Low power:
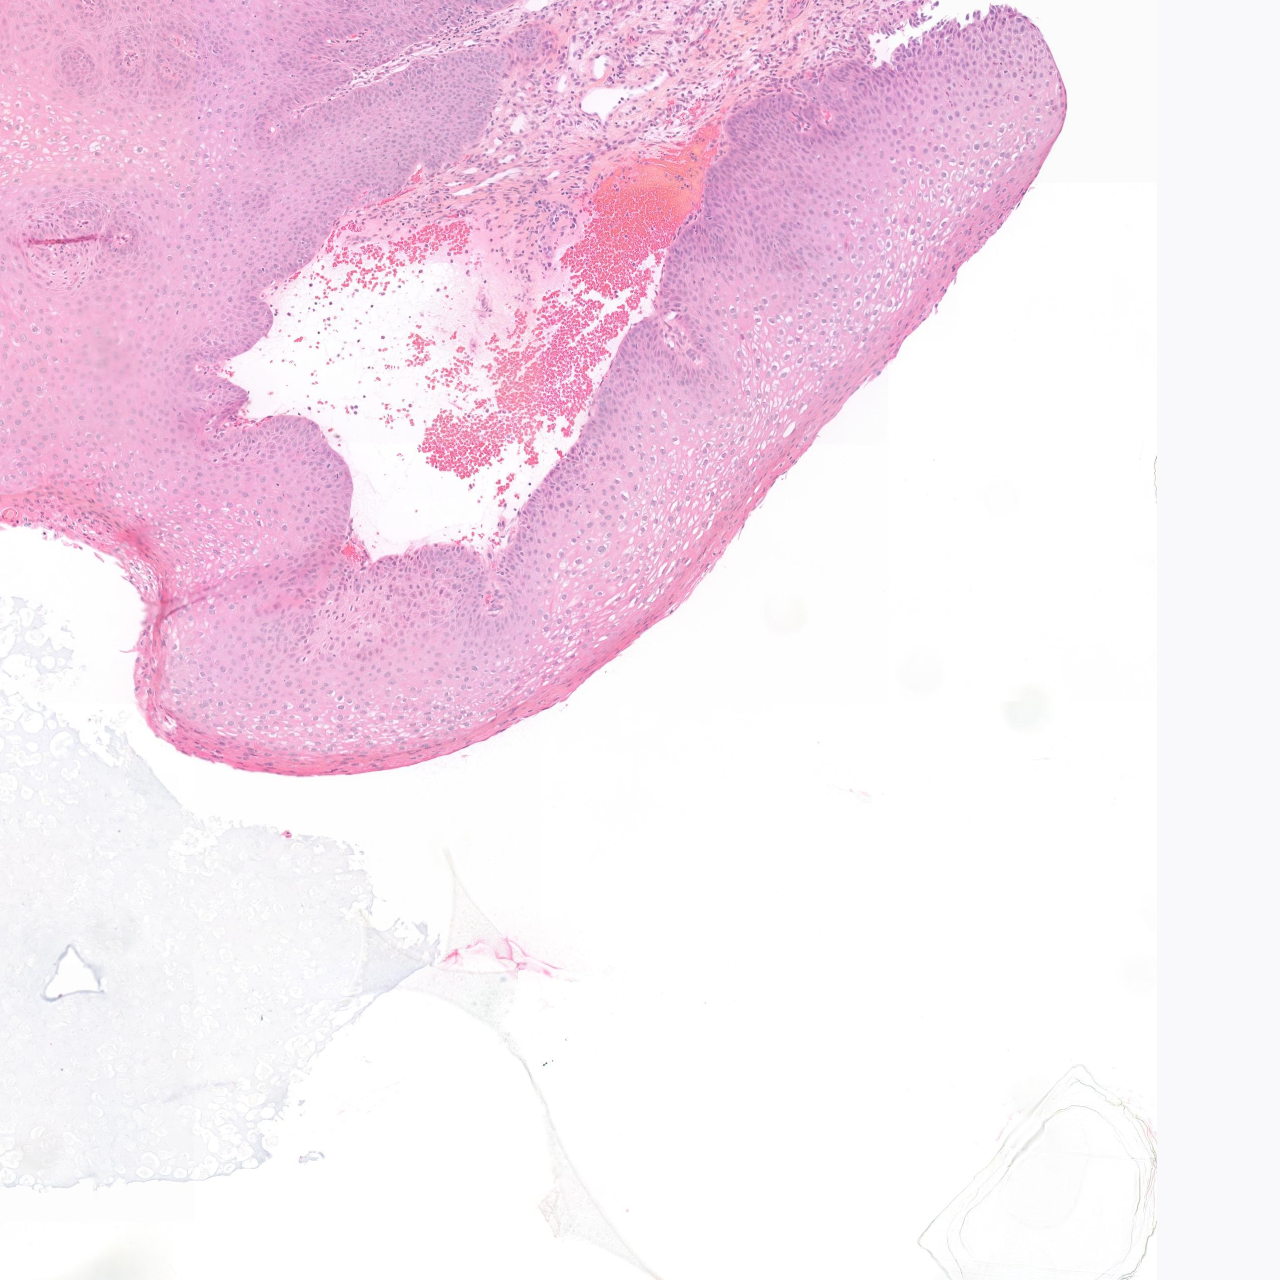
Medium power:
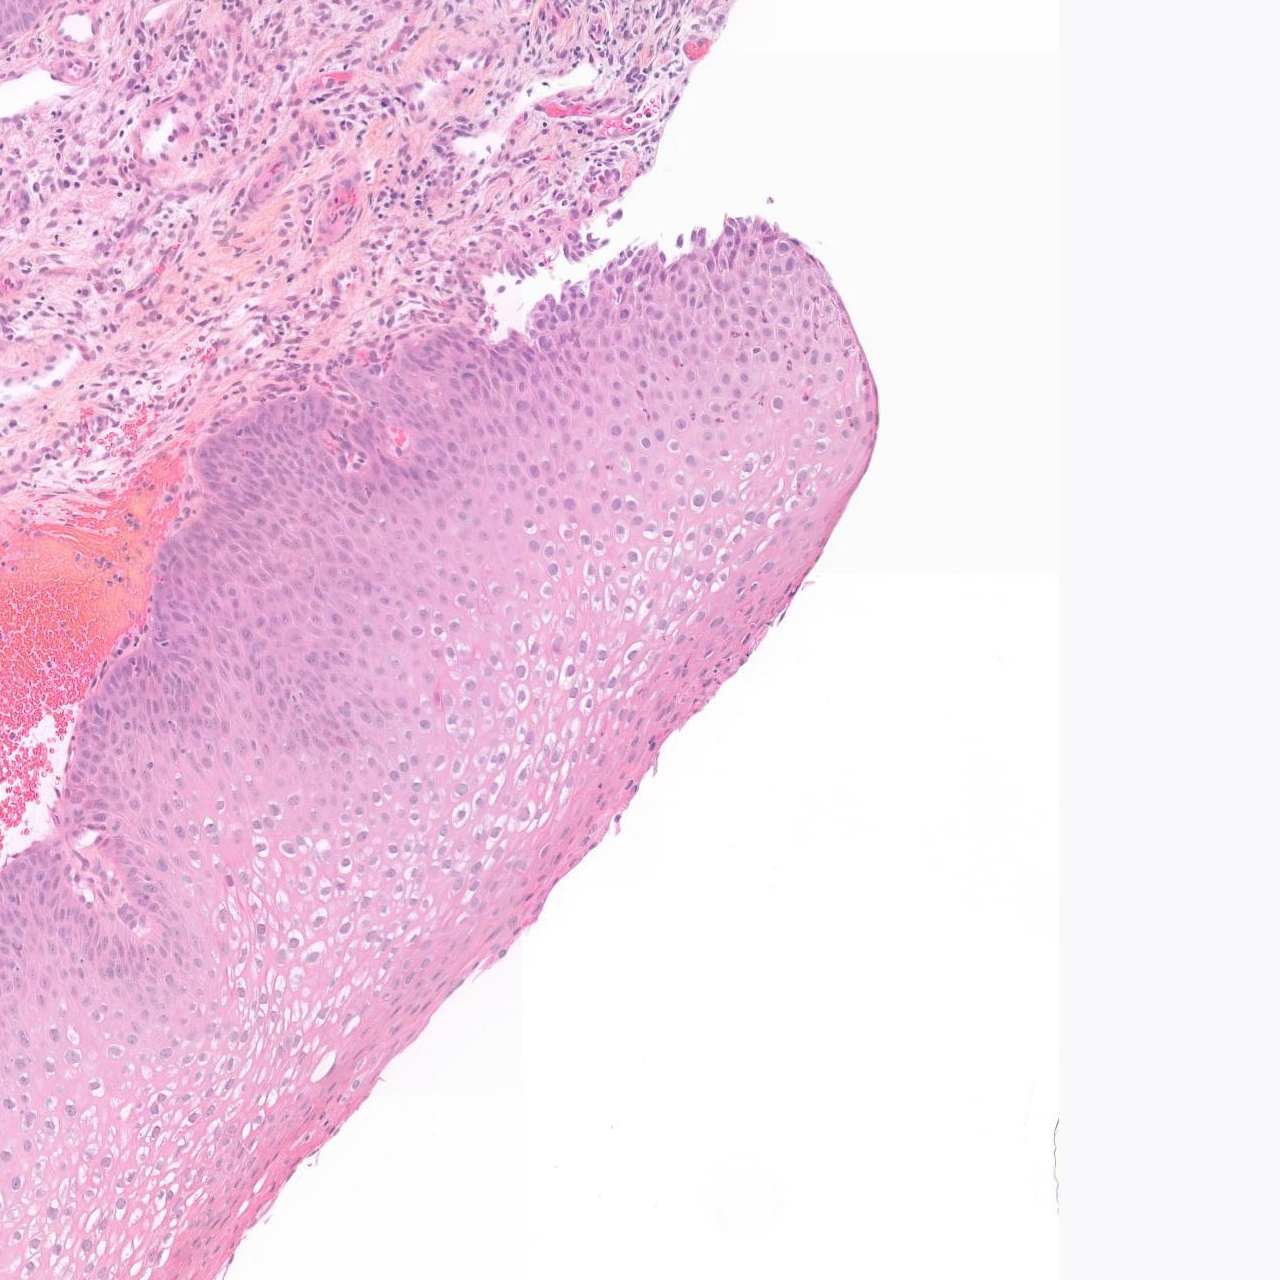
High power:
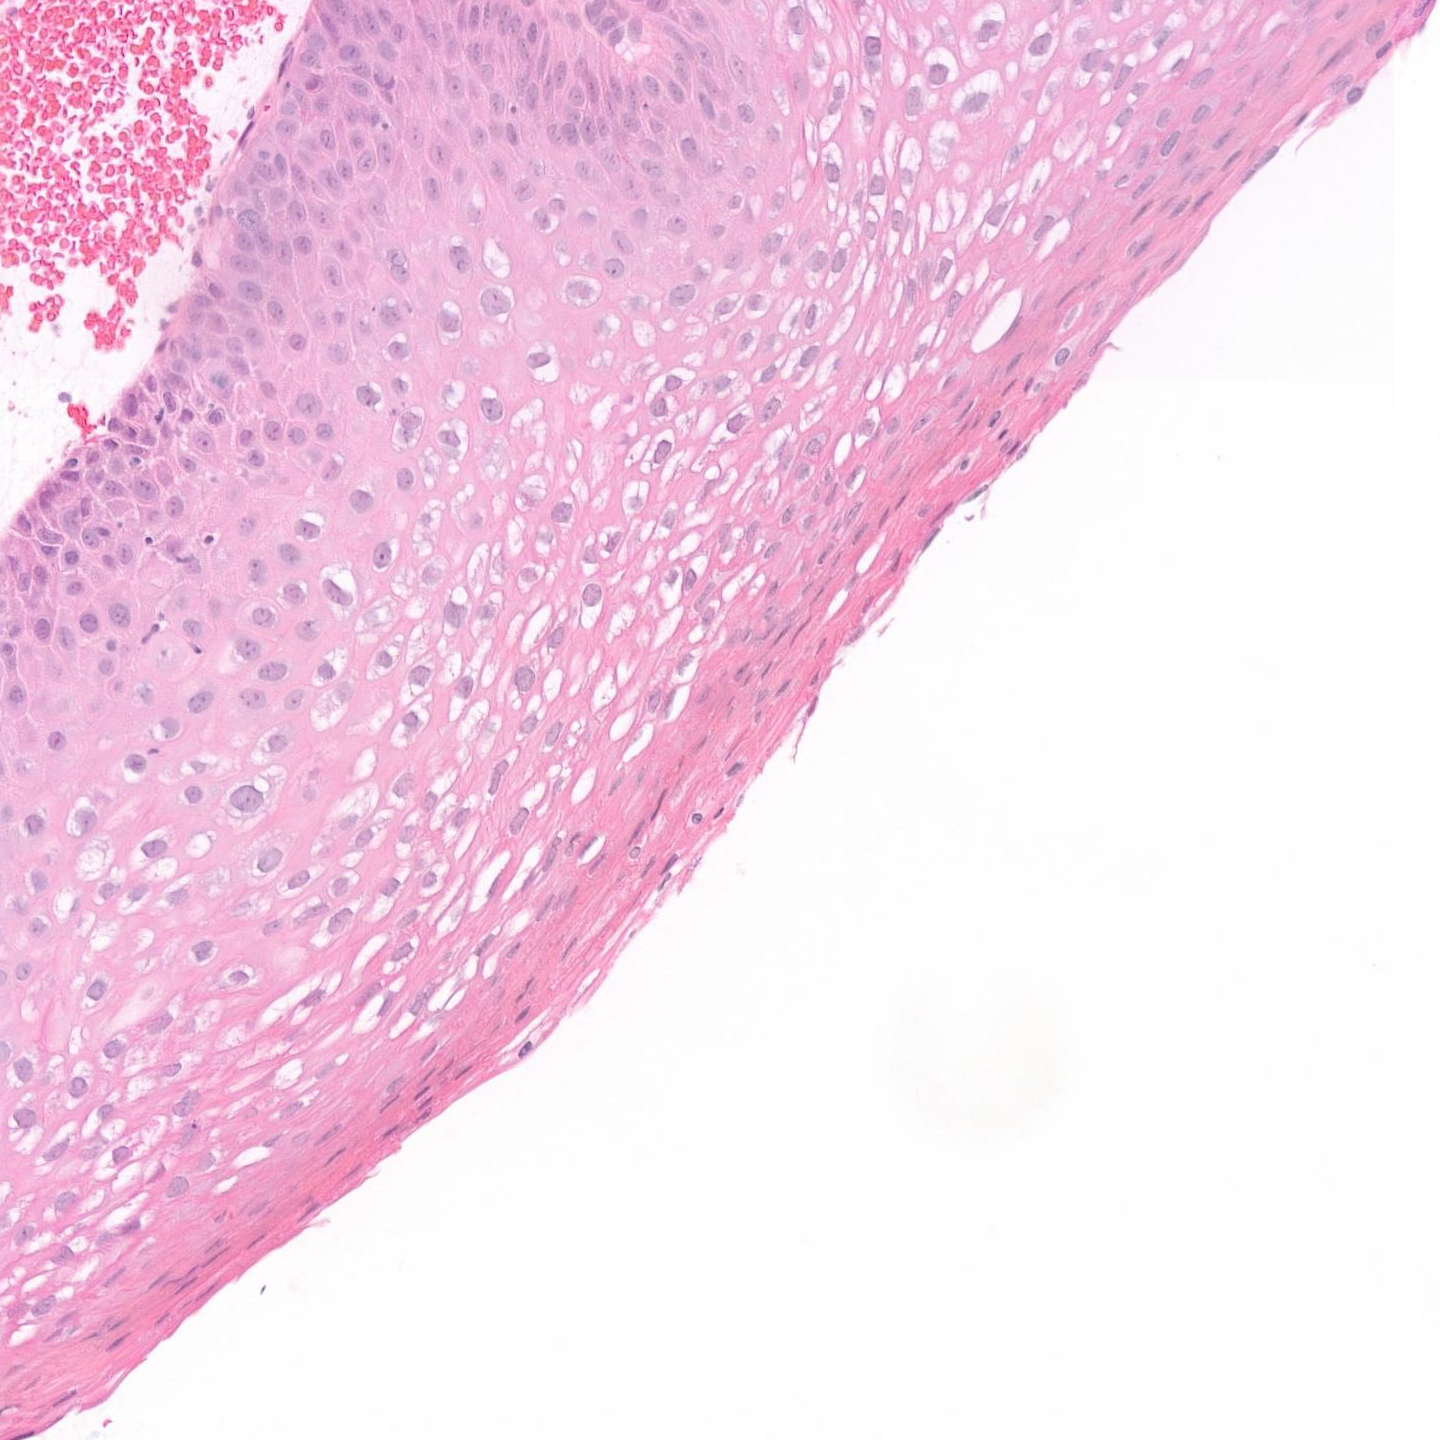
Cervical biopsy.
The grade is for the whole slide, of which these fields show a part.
Most severe finding on the slide: LSIL (low-grade squamous intraepithelial lesion).